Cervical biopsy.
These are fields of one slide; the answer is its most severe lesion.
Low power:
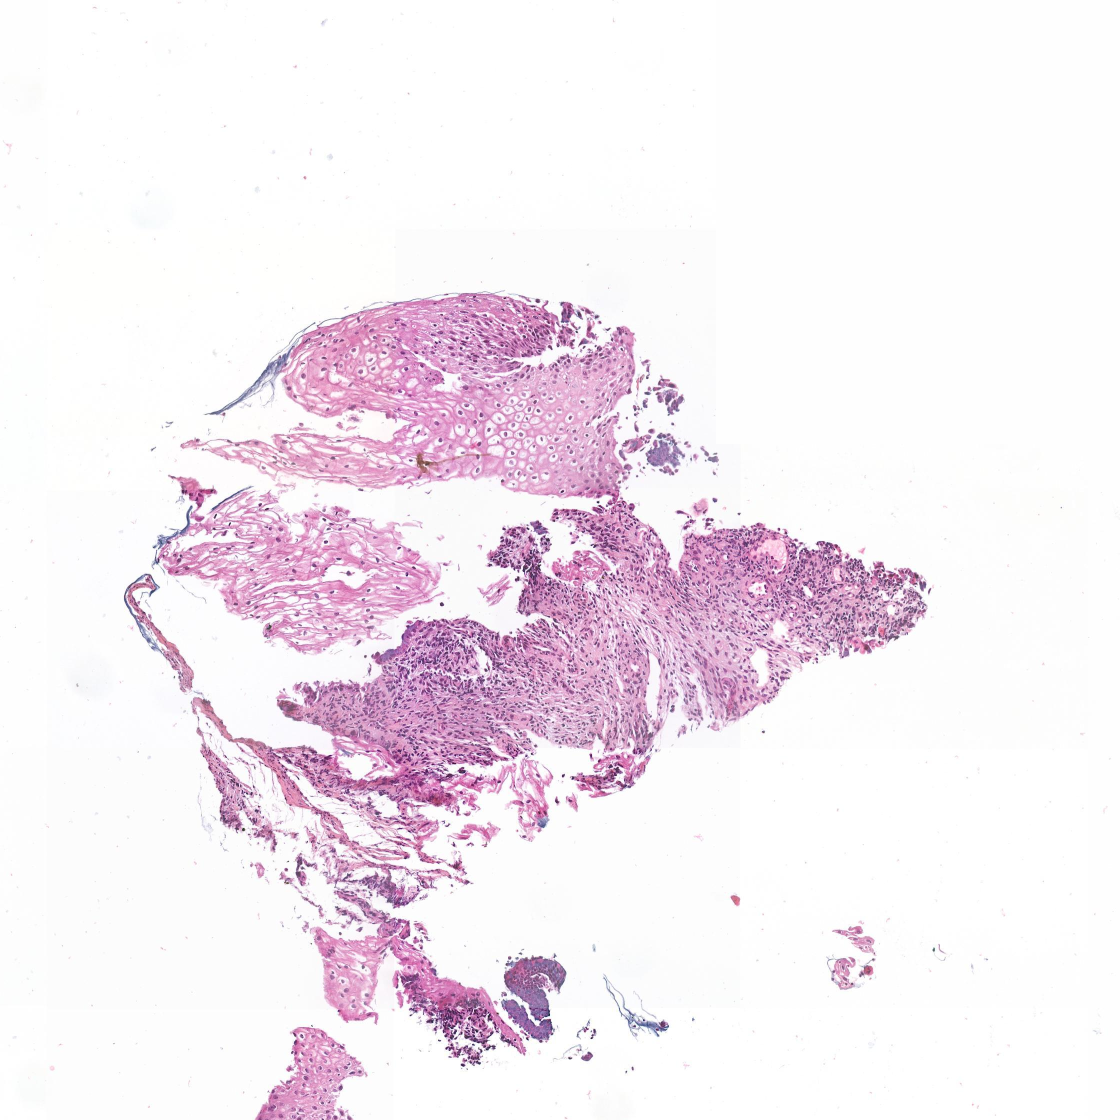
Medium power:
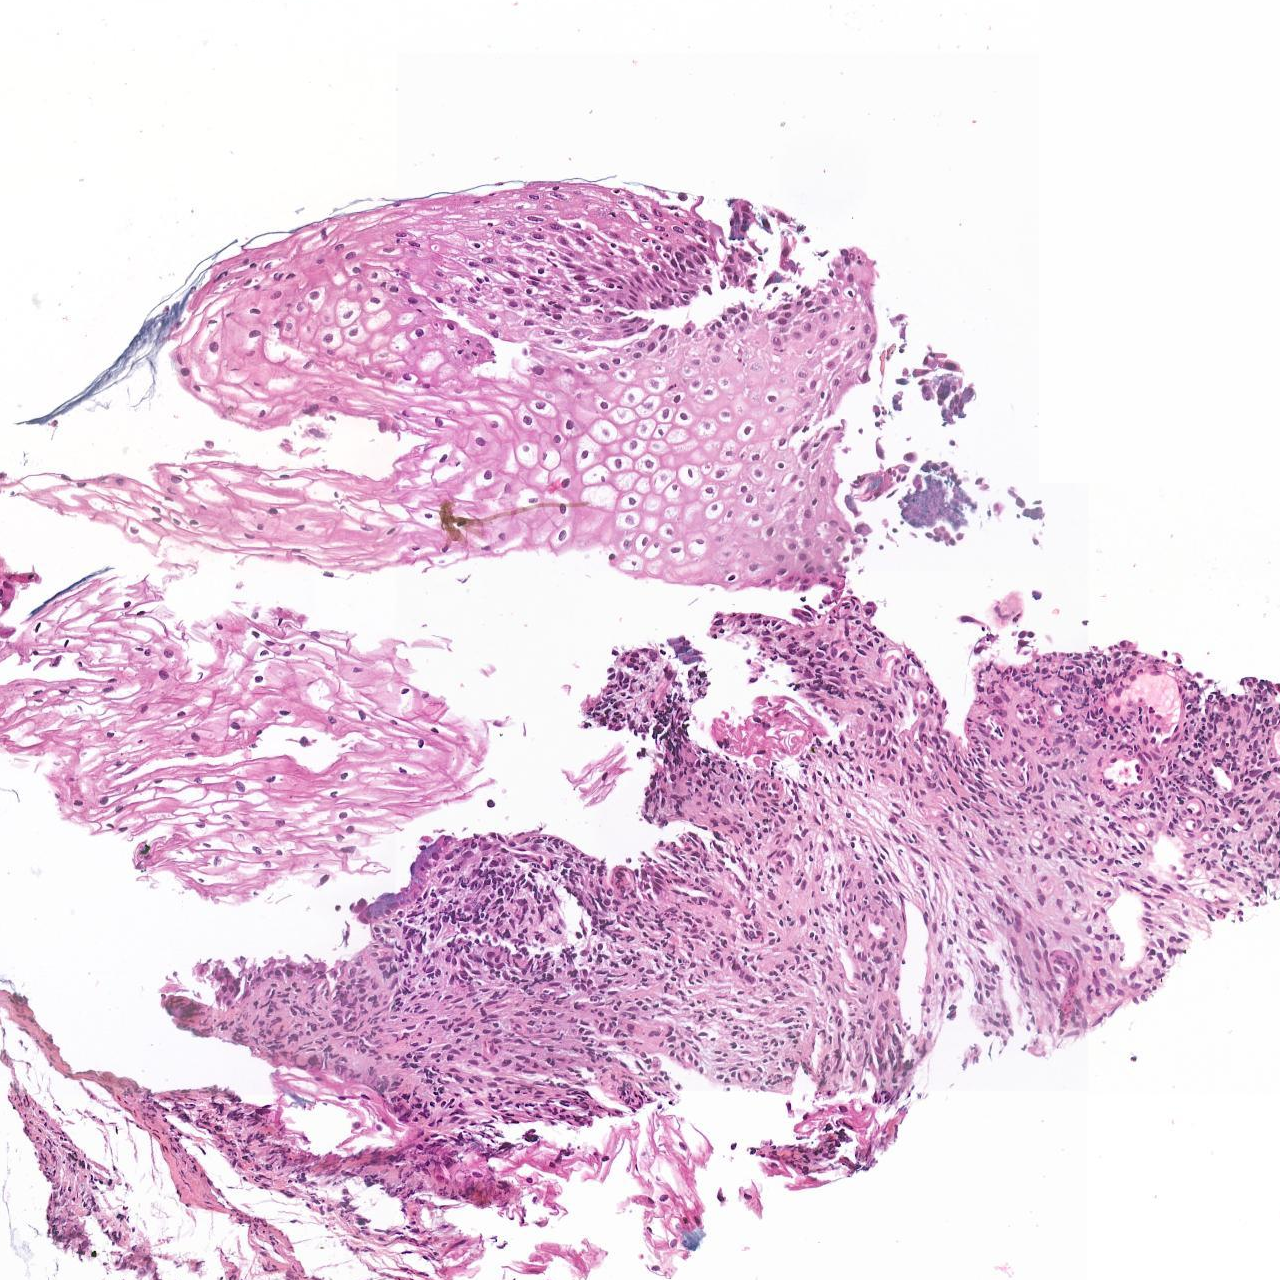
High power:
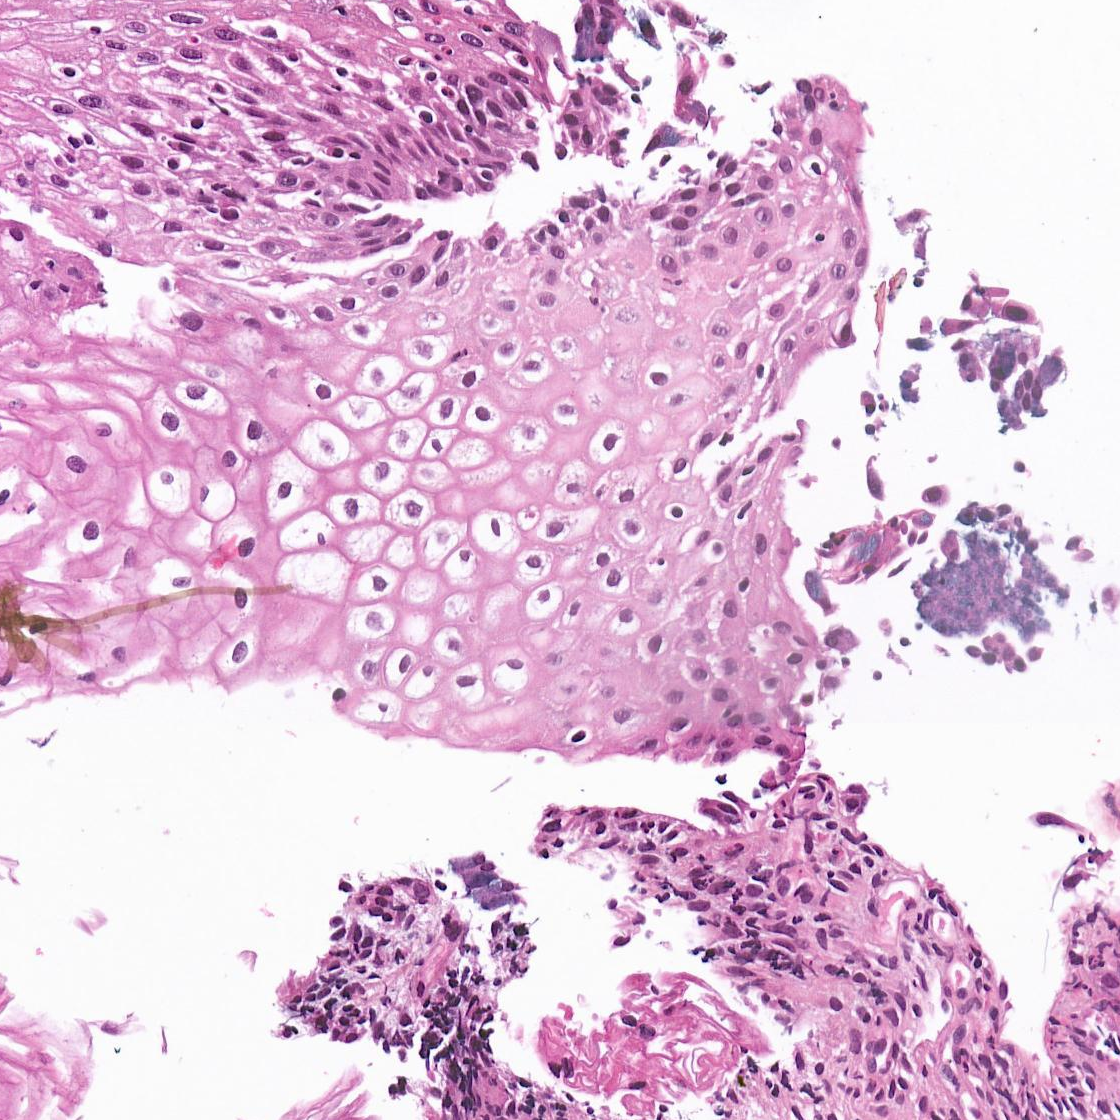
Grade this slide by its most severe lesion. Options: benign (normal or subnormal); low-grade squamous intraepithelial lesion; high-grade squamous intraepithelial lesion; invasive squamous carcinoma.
Benign (normal or subnormal).